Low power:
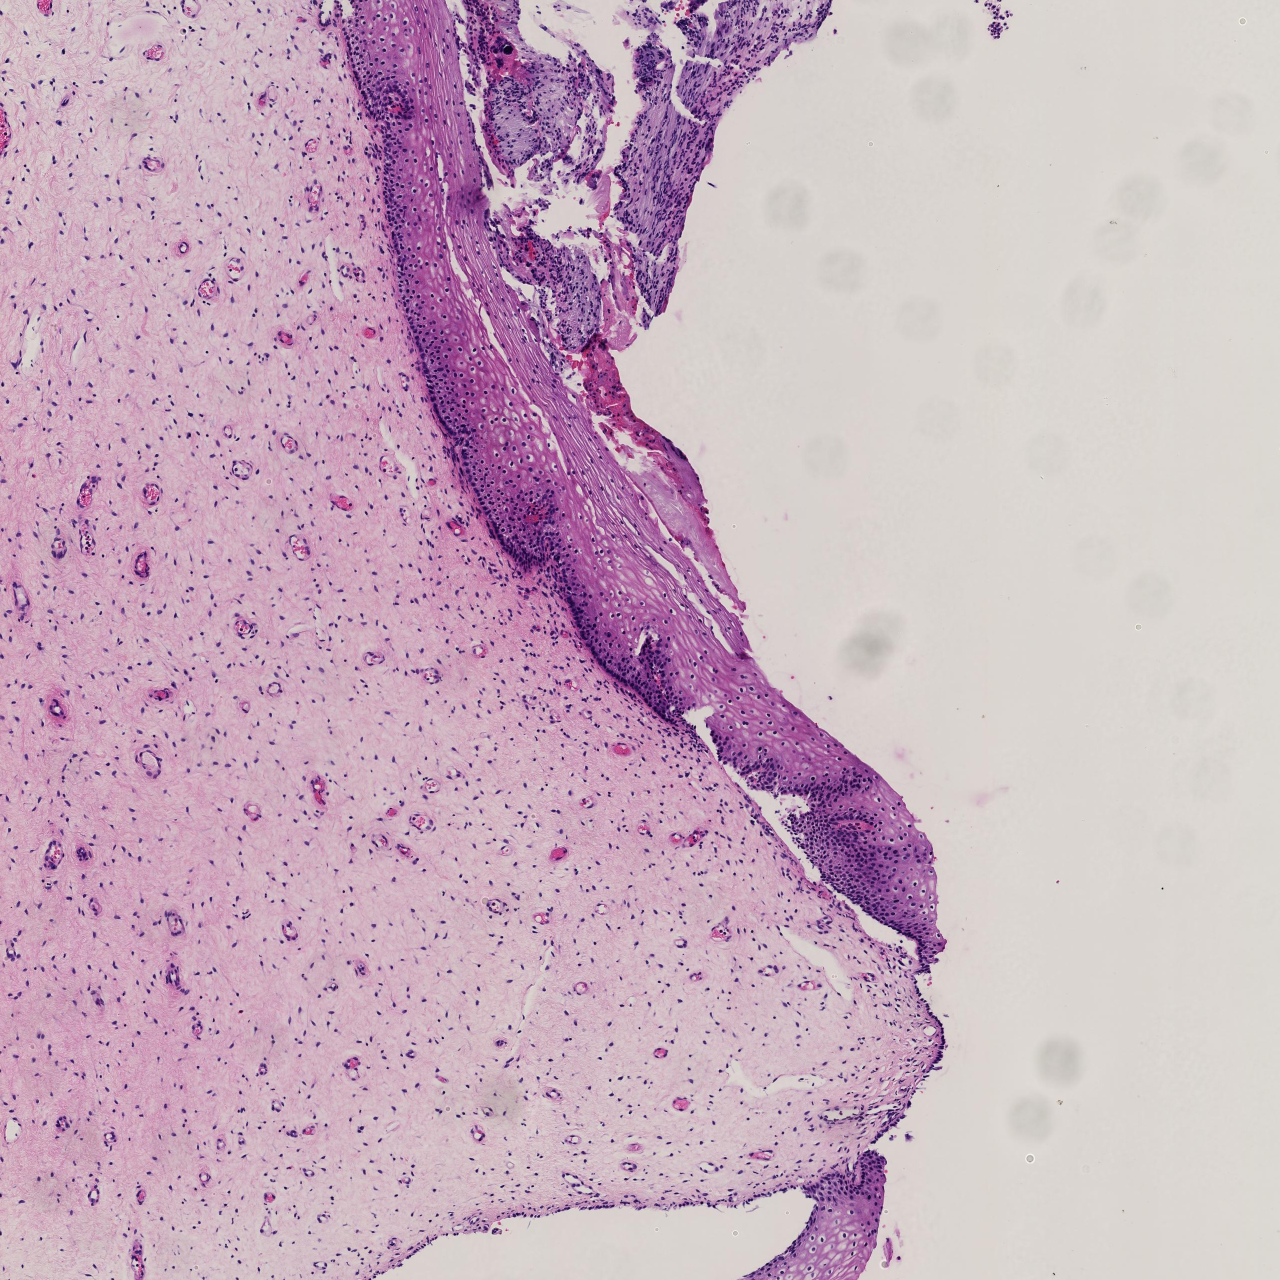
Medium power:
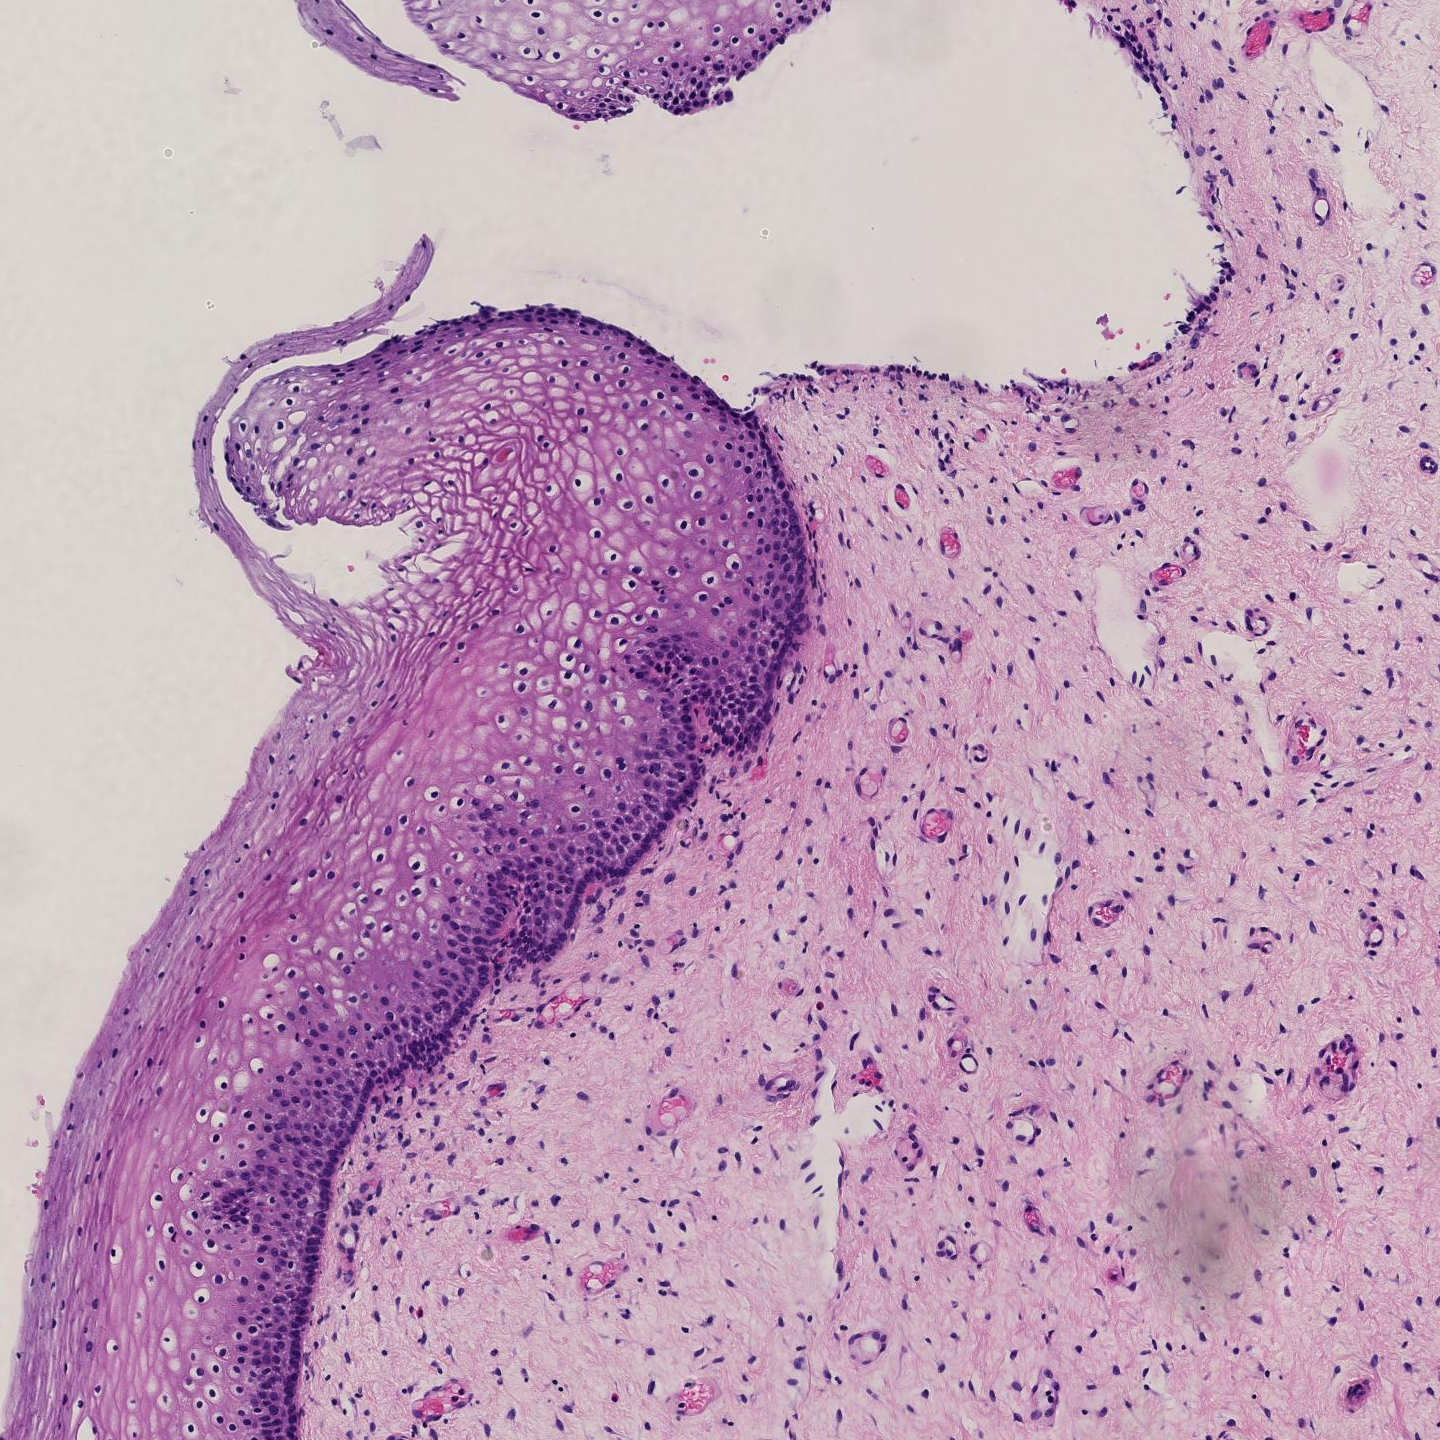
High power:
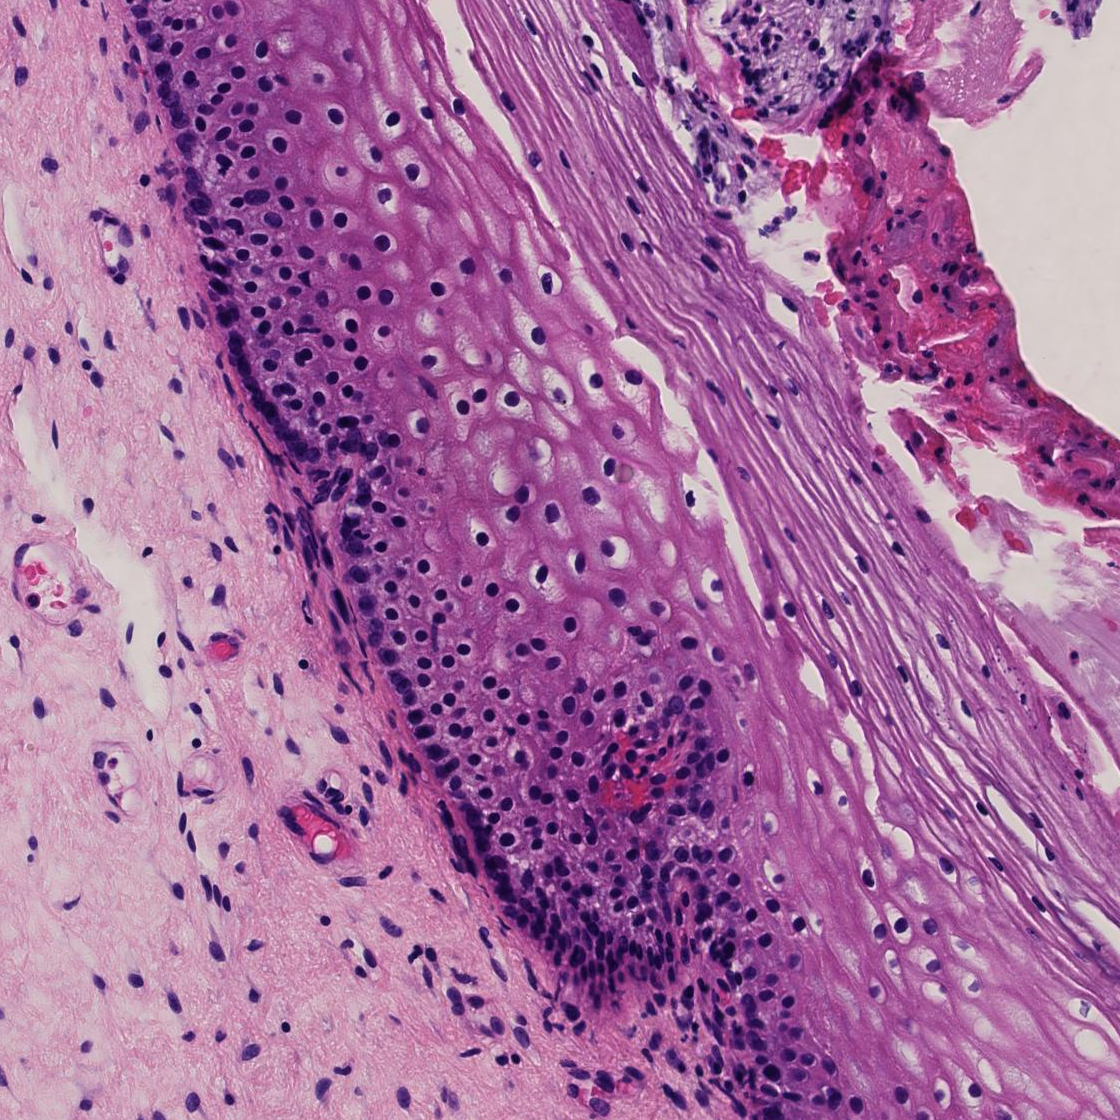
Cervical biopsy.
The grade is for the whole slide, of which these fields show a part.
Slide grade: benign.